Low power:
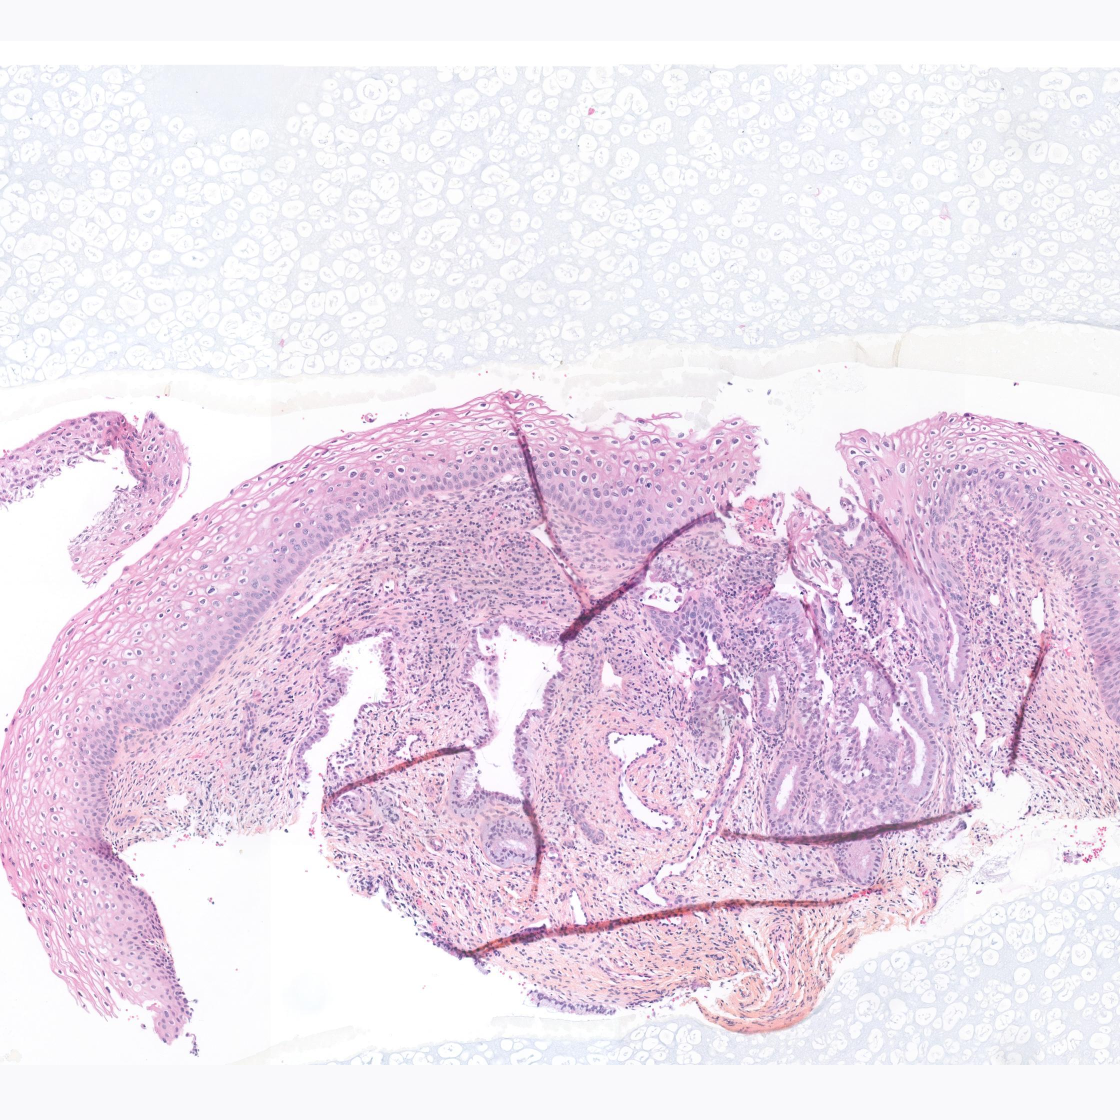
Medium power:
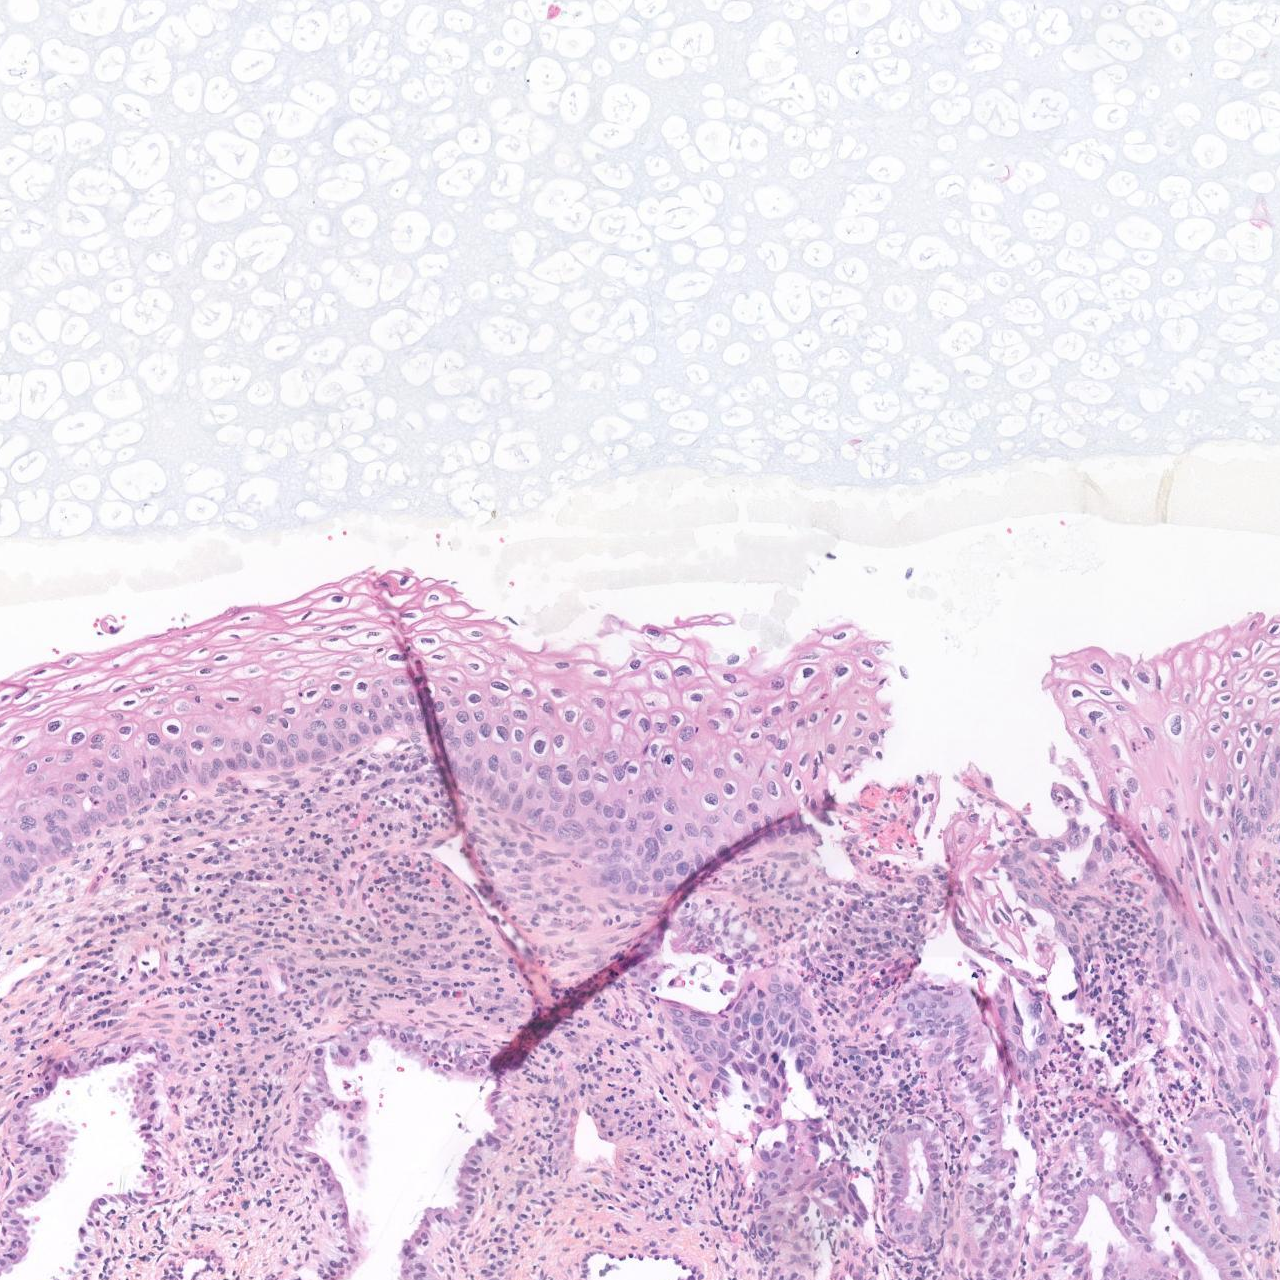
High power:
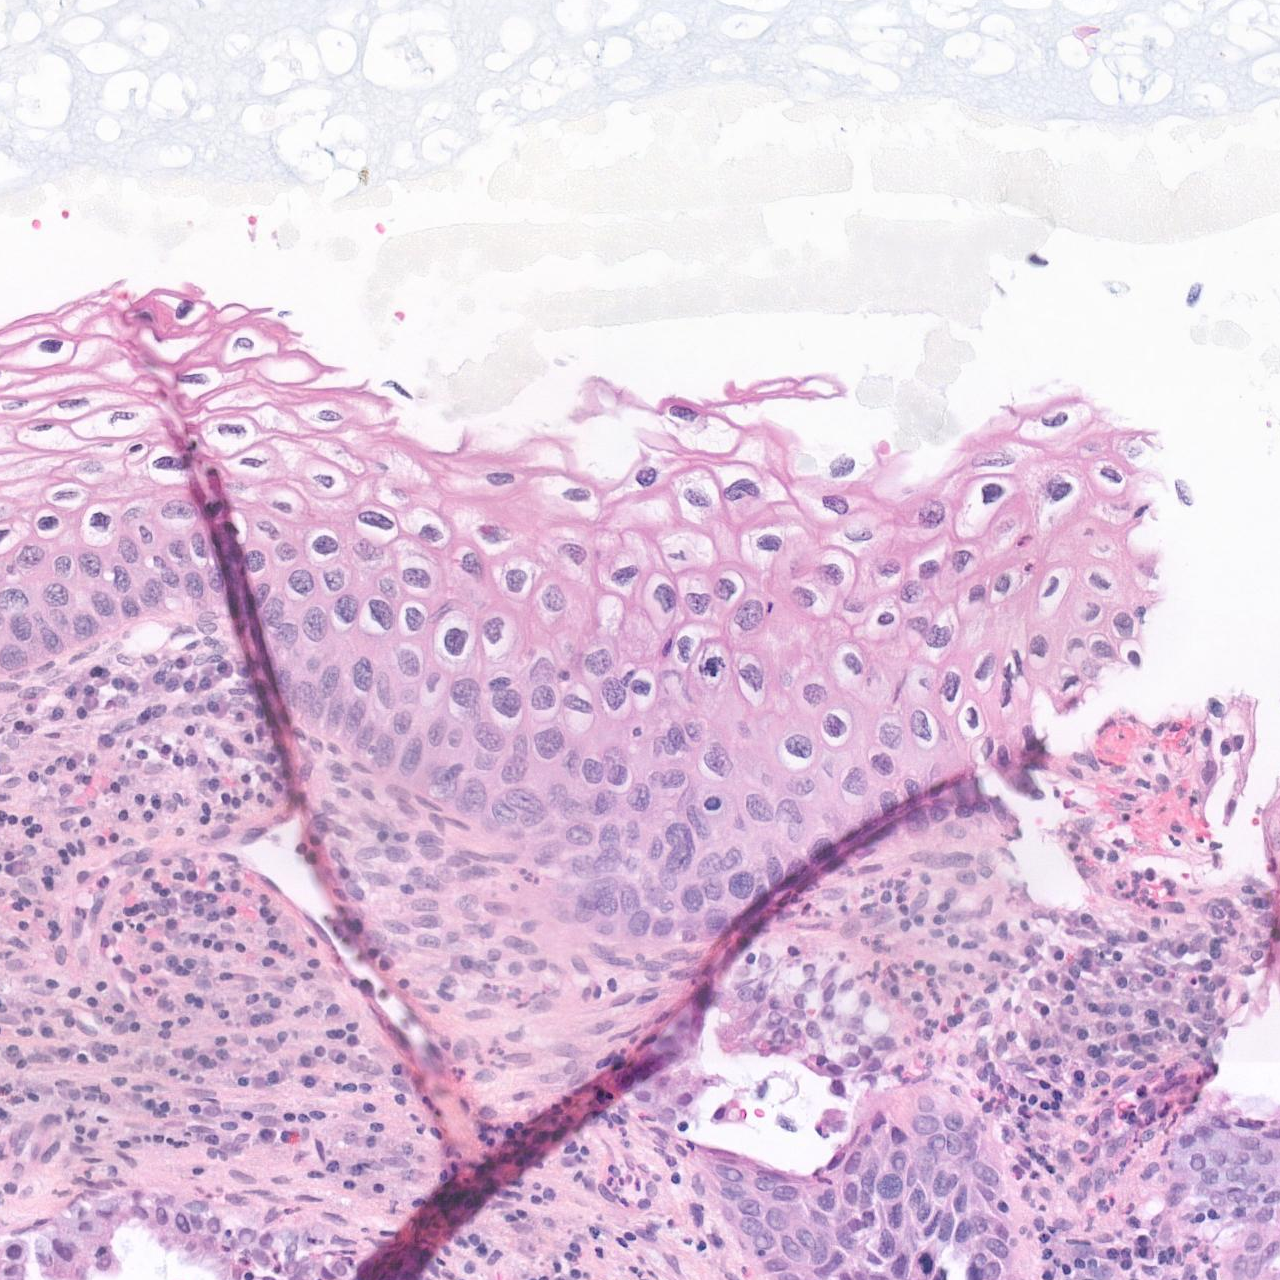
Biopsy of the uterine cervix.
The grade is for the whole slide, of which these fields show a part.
Most severe finding on the slide: low-grade squamous intraepithelial lesion.